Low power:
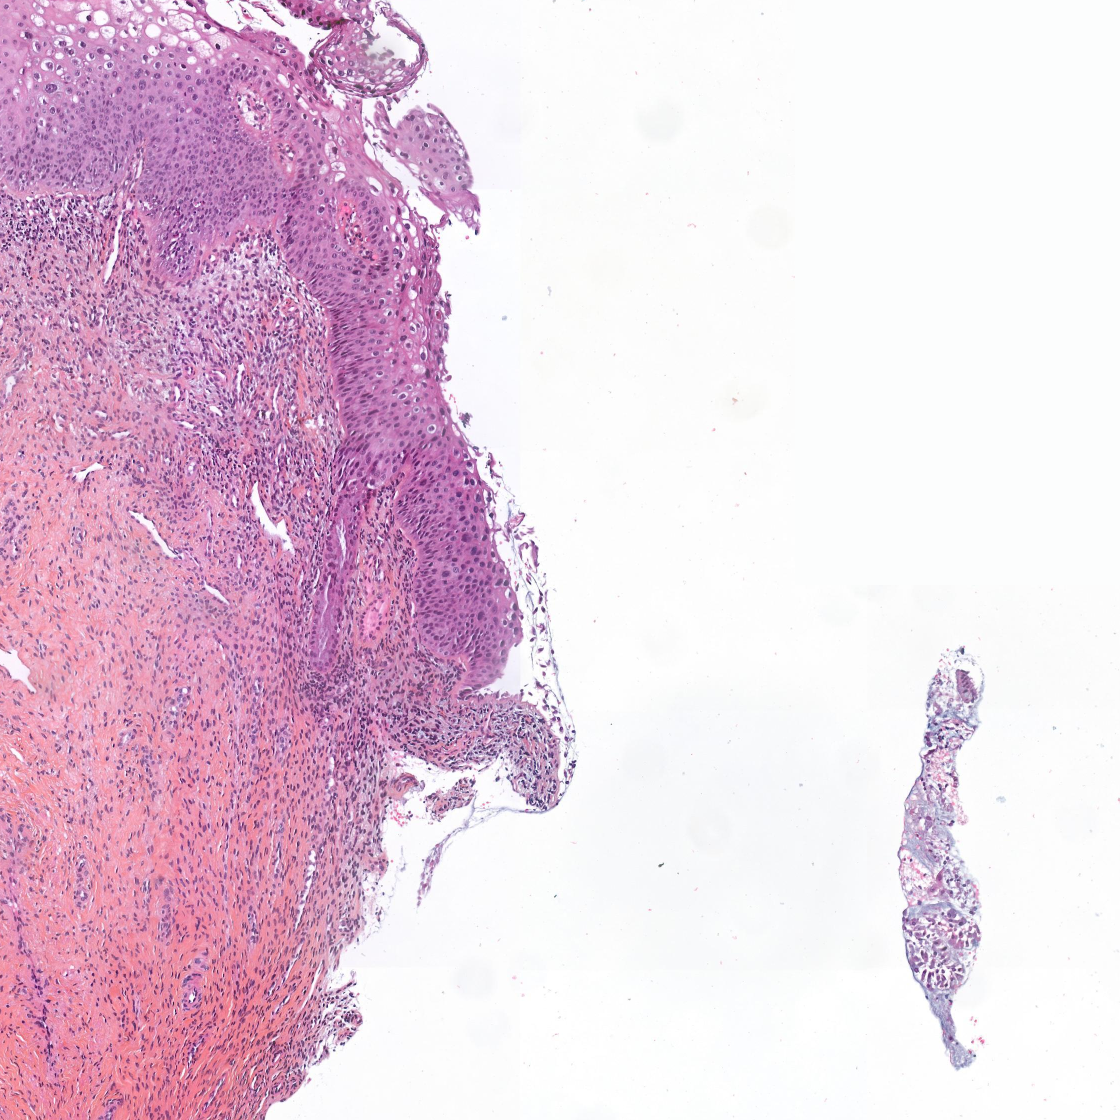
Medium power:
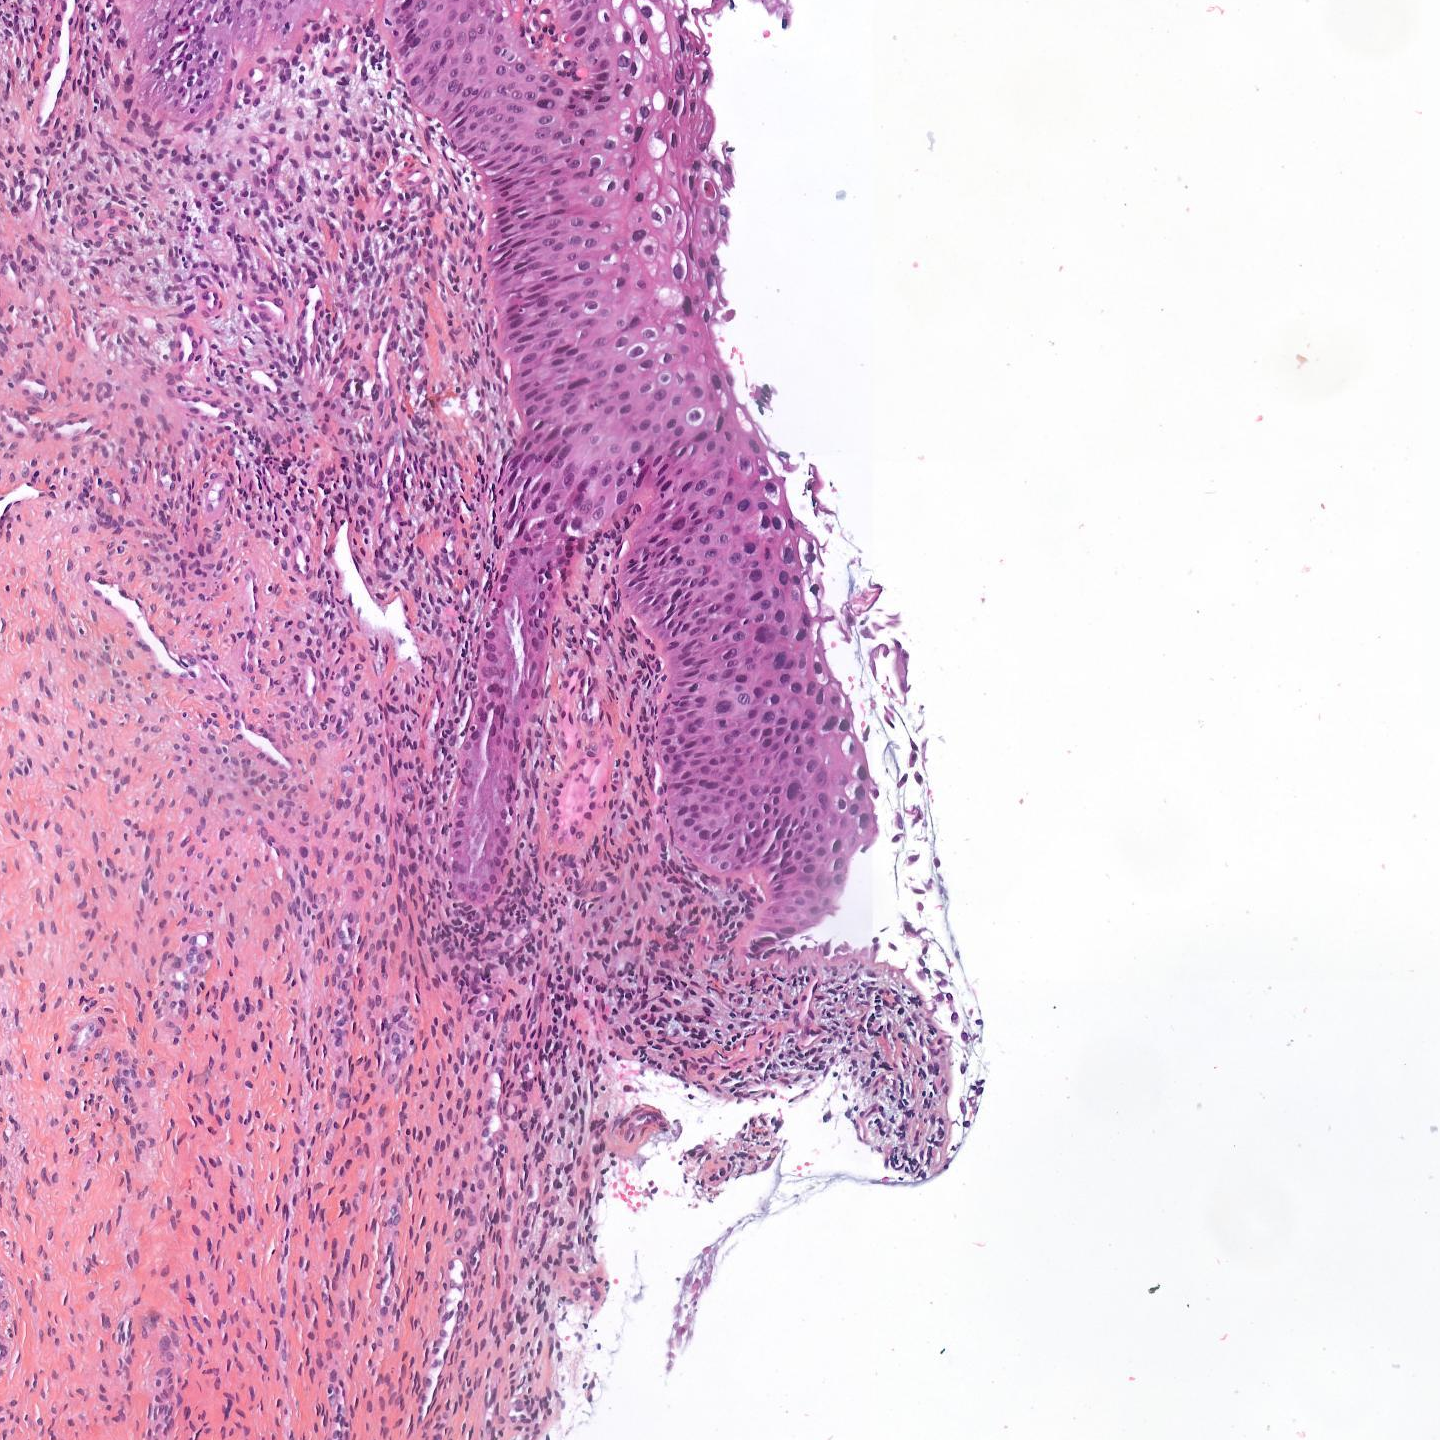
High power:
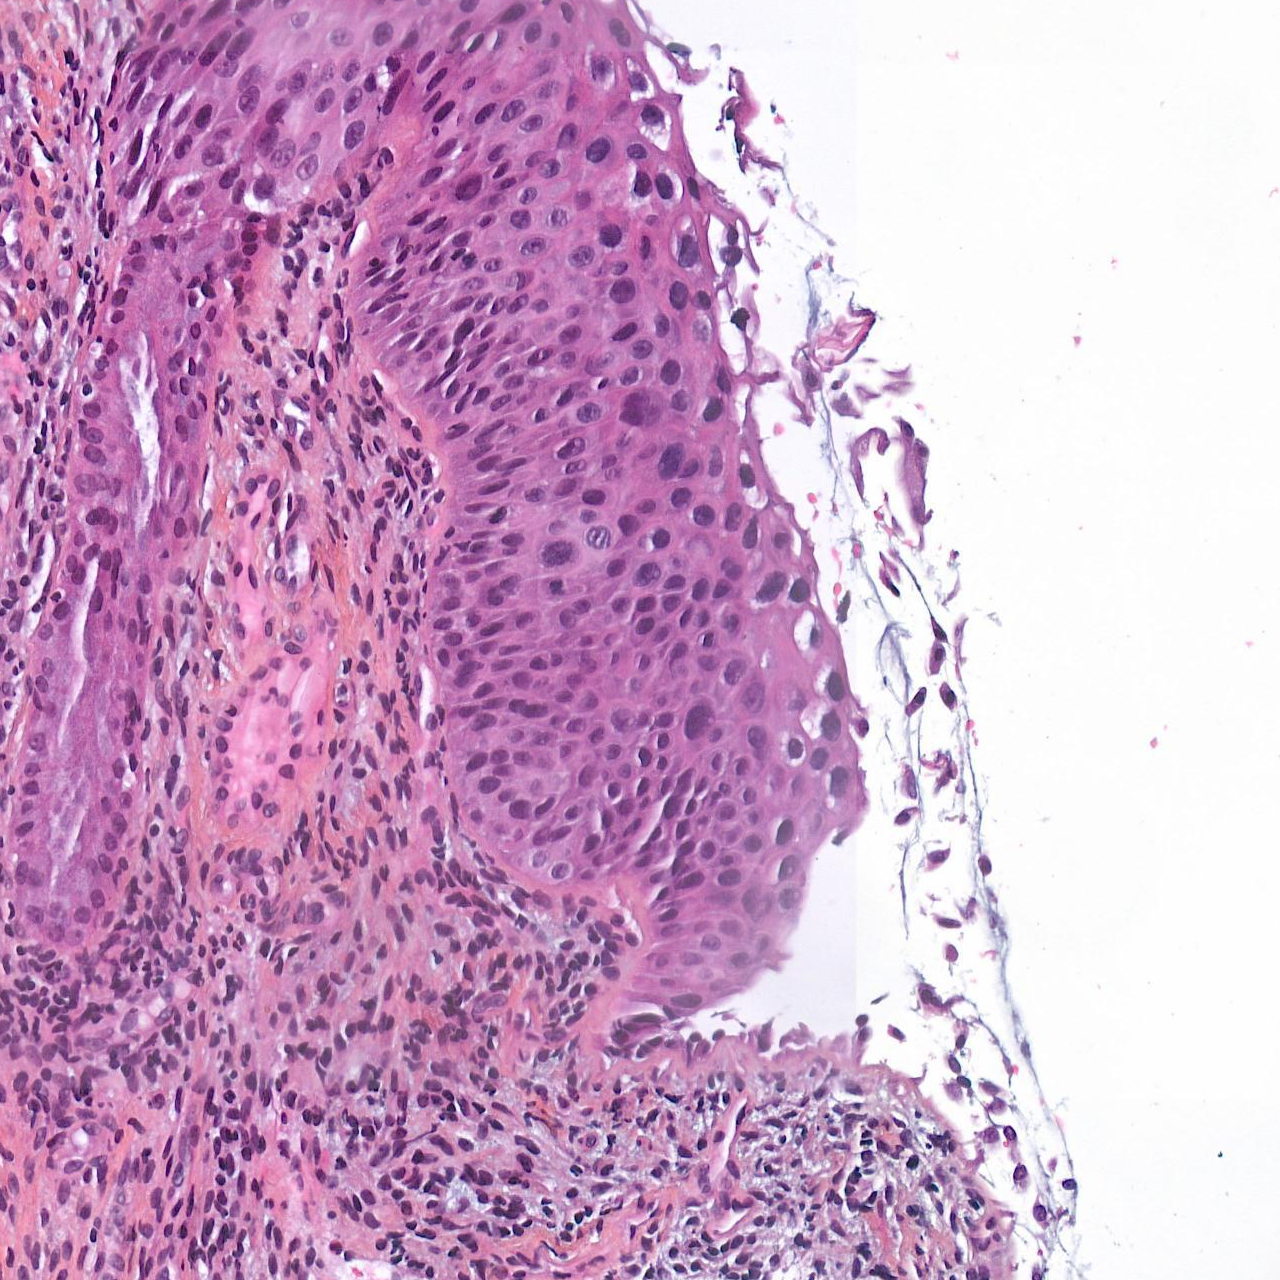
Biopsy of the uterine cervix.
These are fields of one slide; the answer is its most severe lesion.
Slide grade: HSIL (high-grade squamous intraepithelial lesion).